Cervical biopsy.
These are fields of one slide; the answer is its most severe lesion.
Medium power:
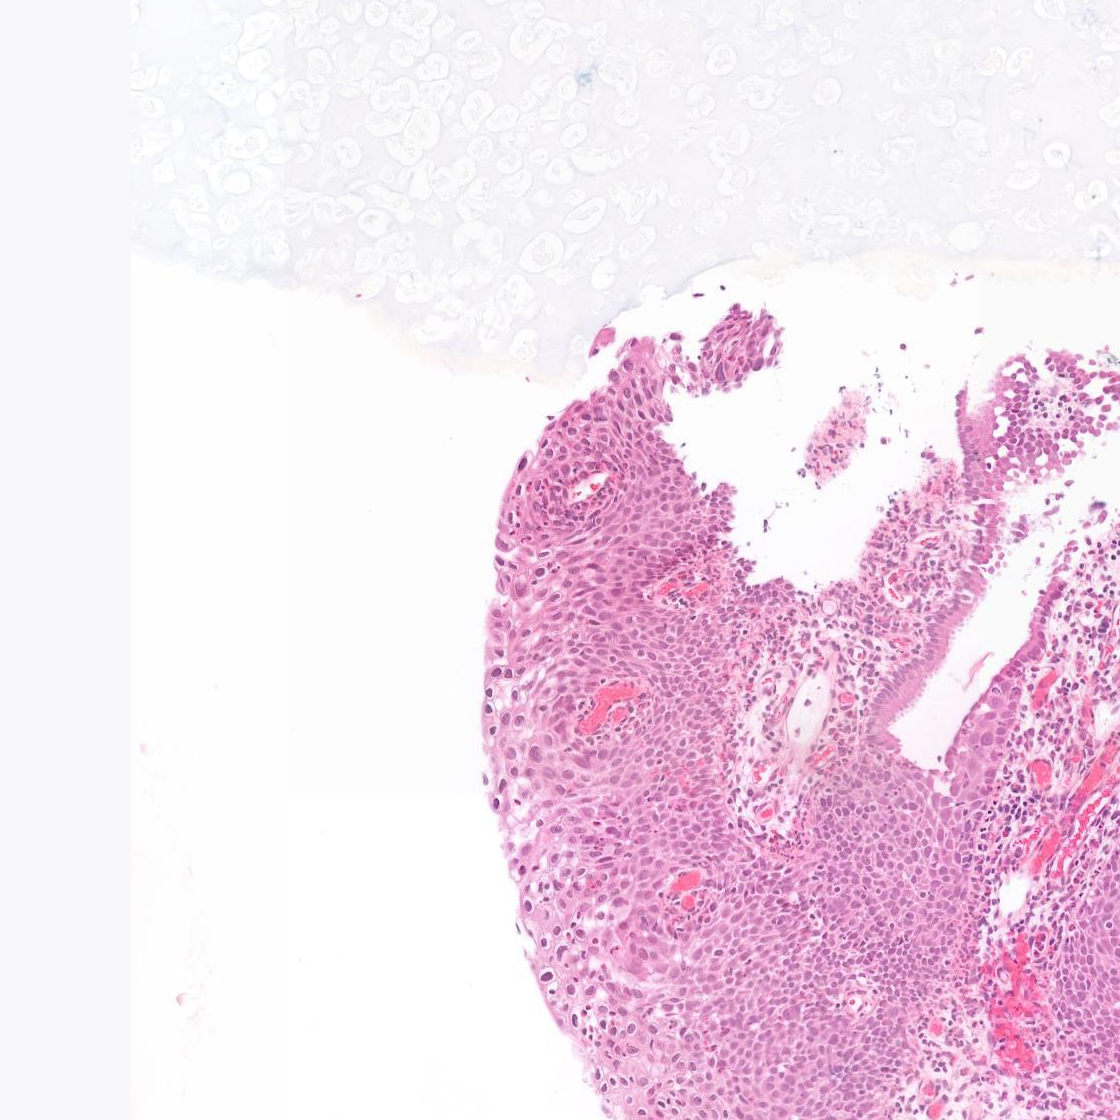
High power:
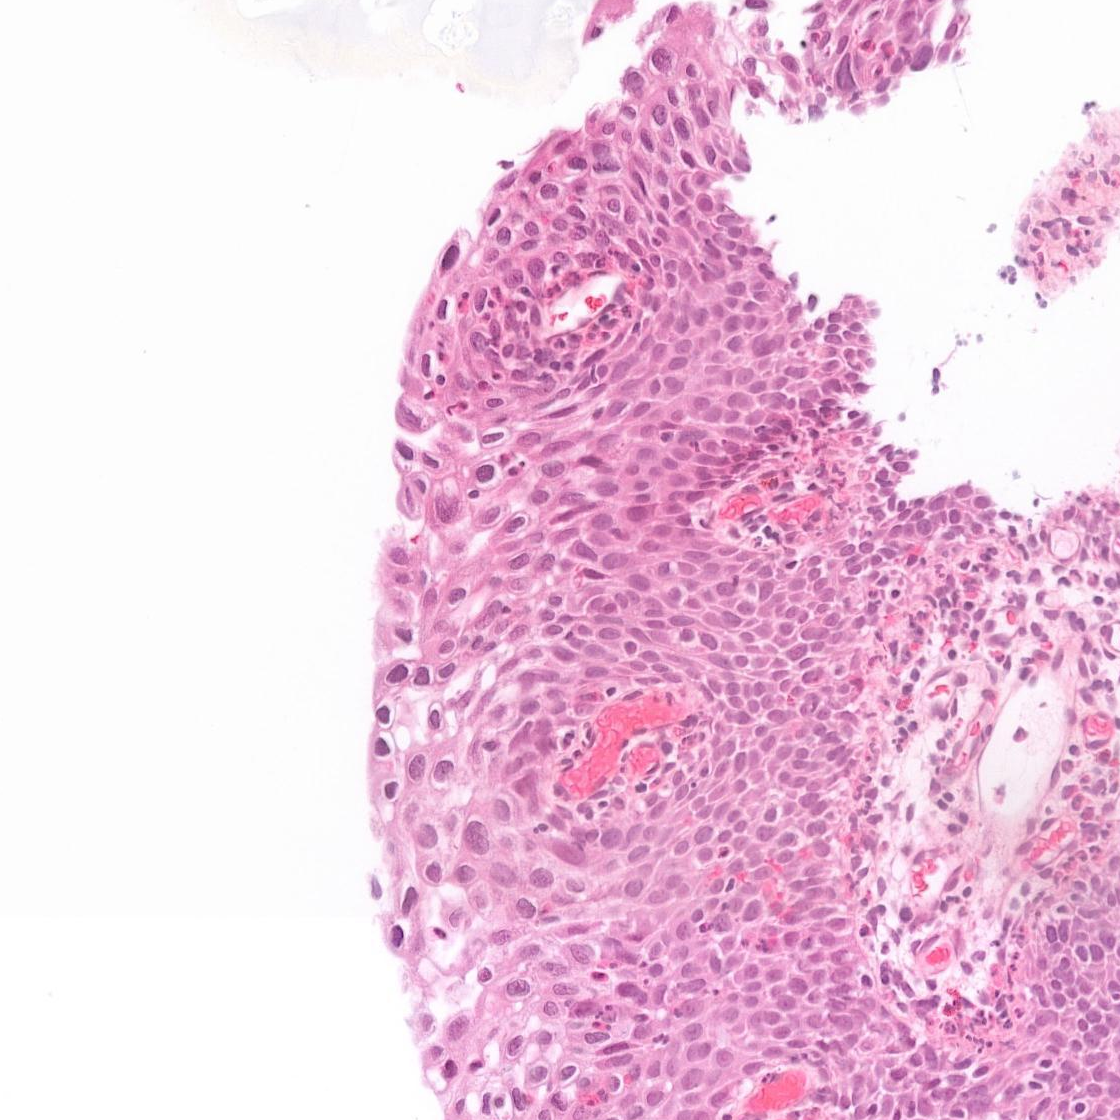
Slide grade: high-grade squamous intraepithelial lesion.